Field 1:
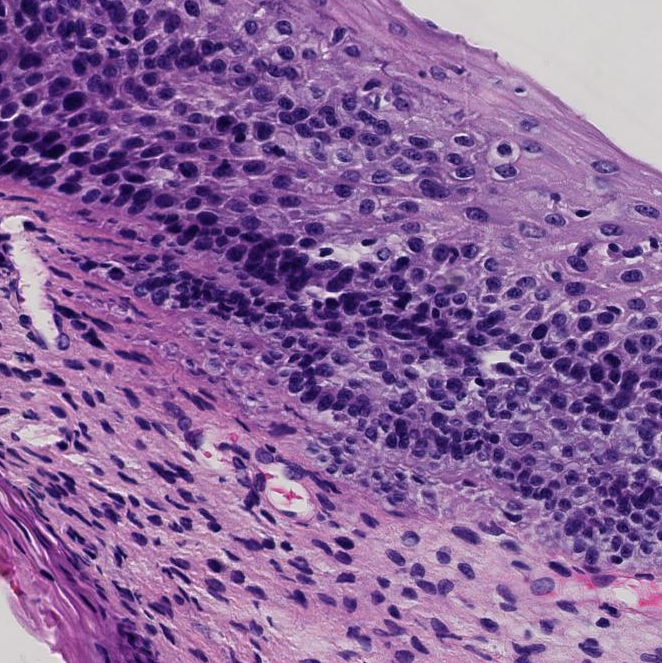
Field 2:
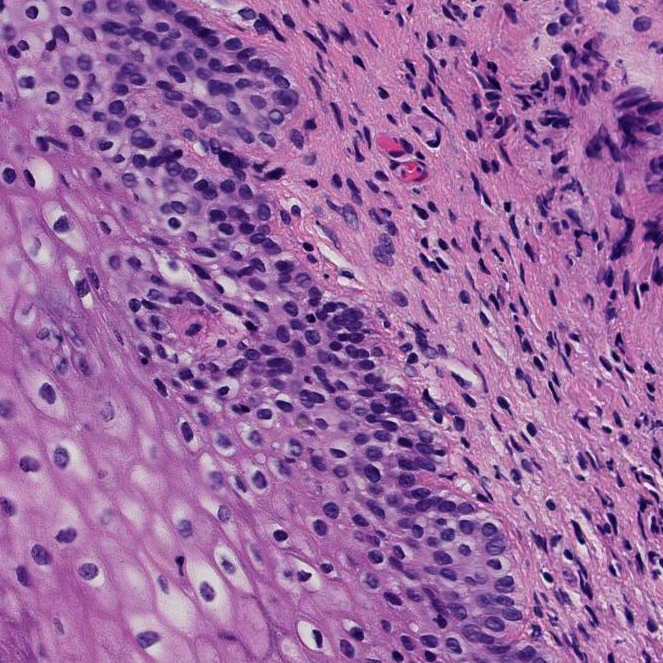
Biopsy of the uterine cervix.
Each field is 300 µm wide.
Field 1: benign.
Field 2: benign.